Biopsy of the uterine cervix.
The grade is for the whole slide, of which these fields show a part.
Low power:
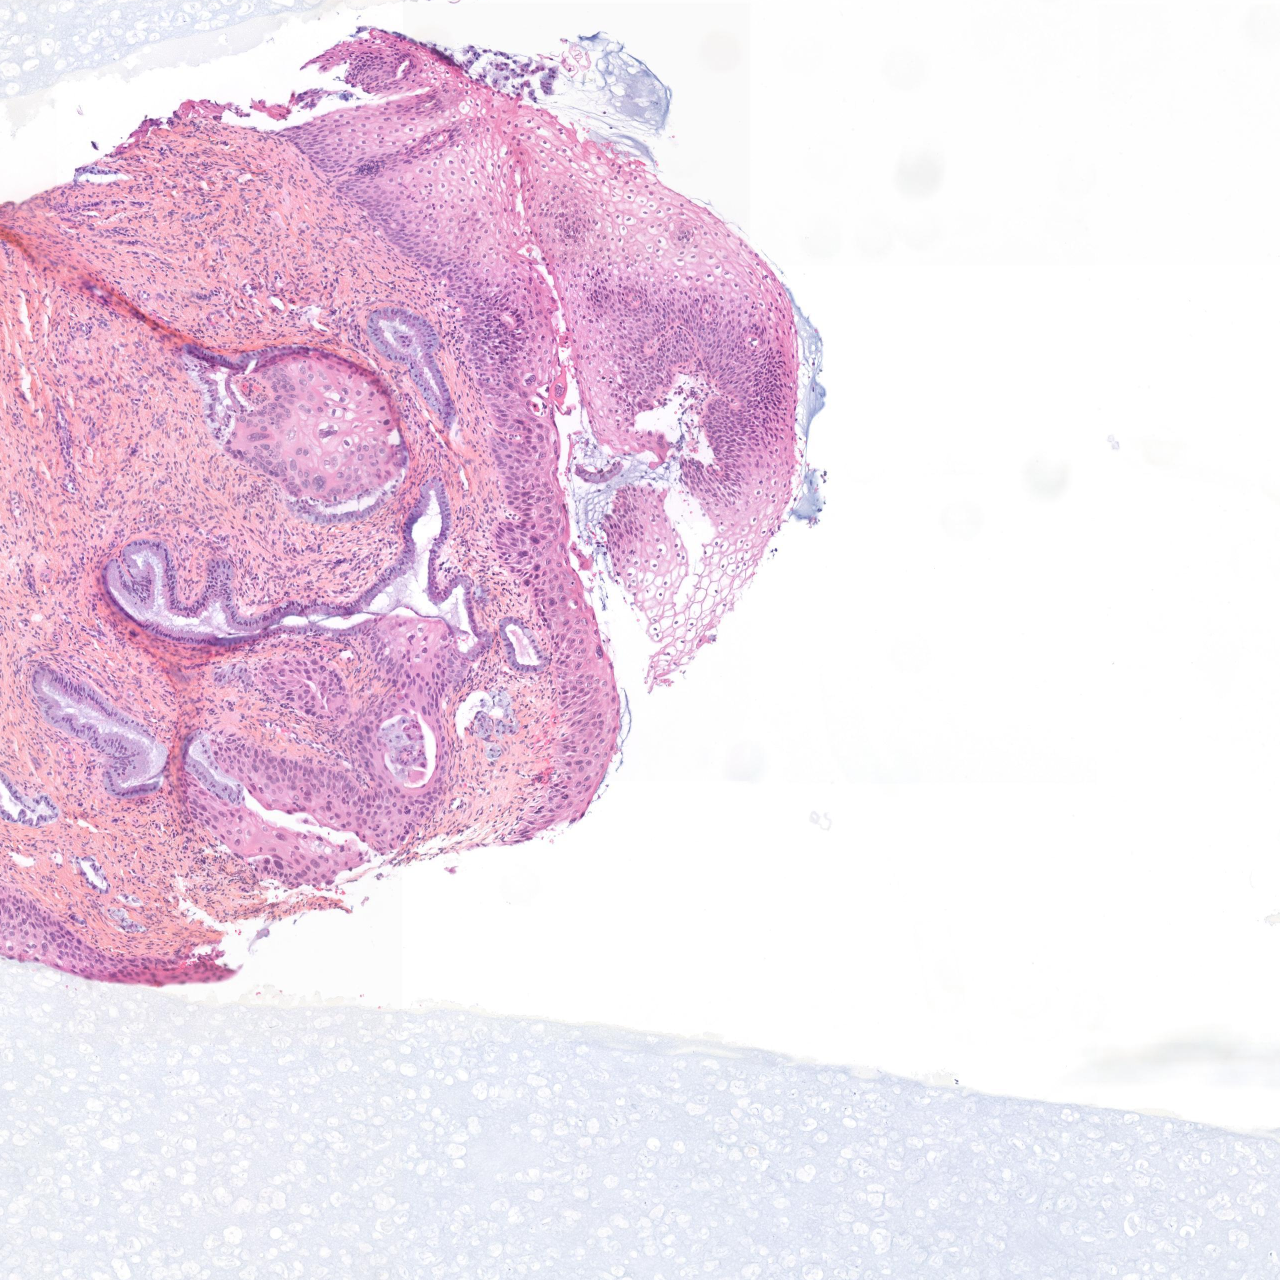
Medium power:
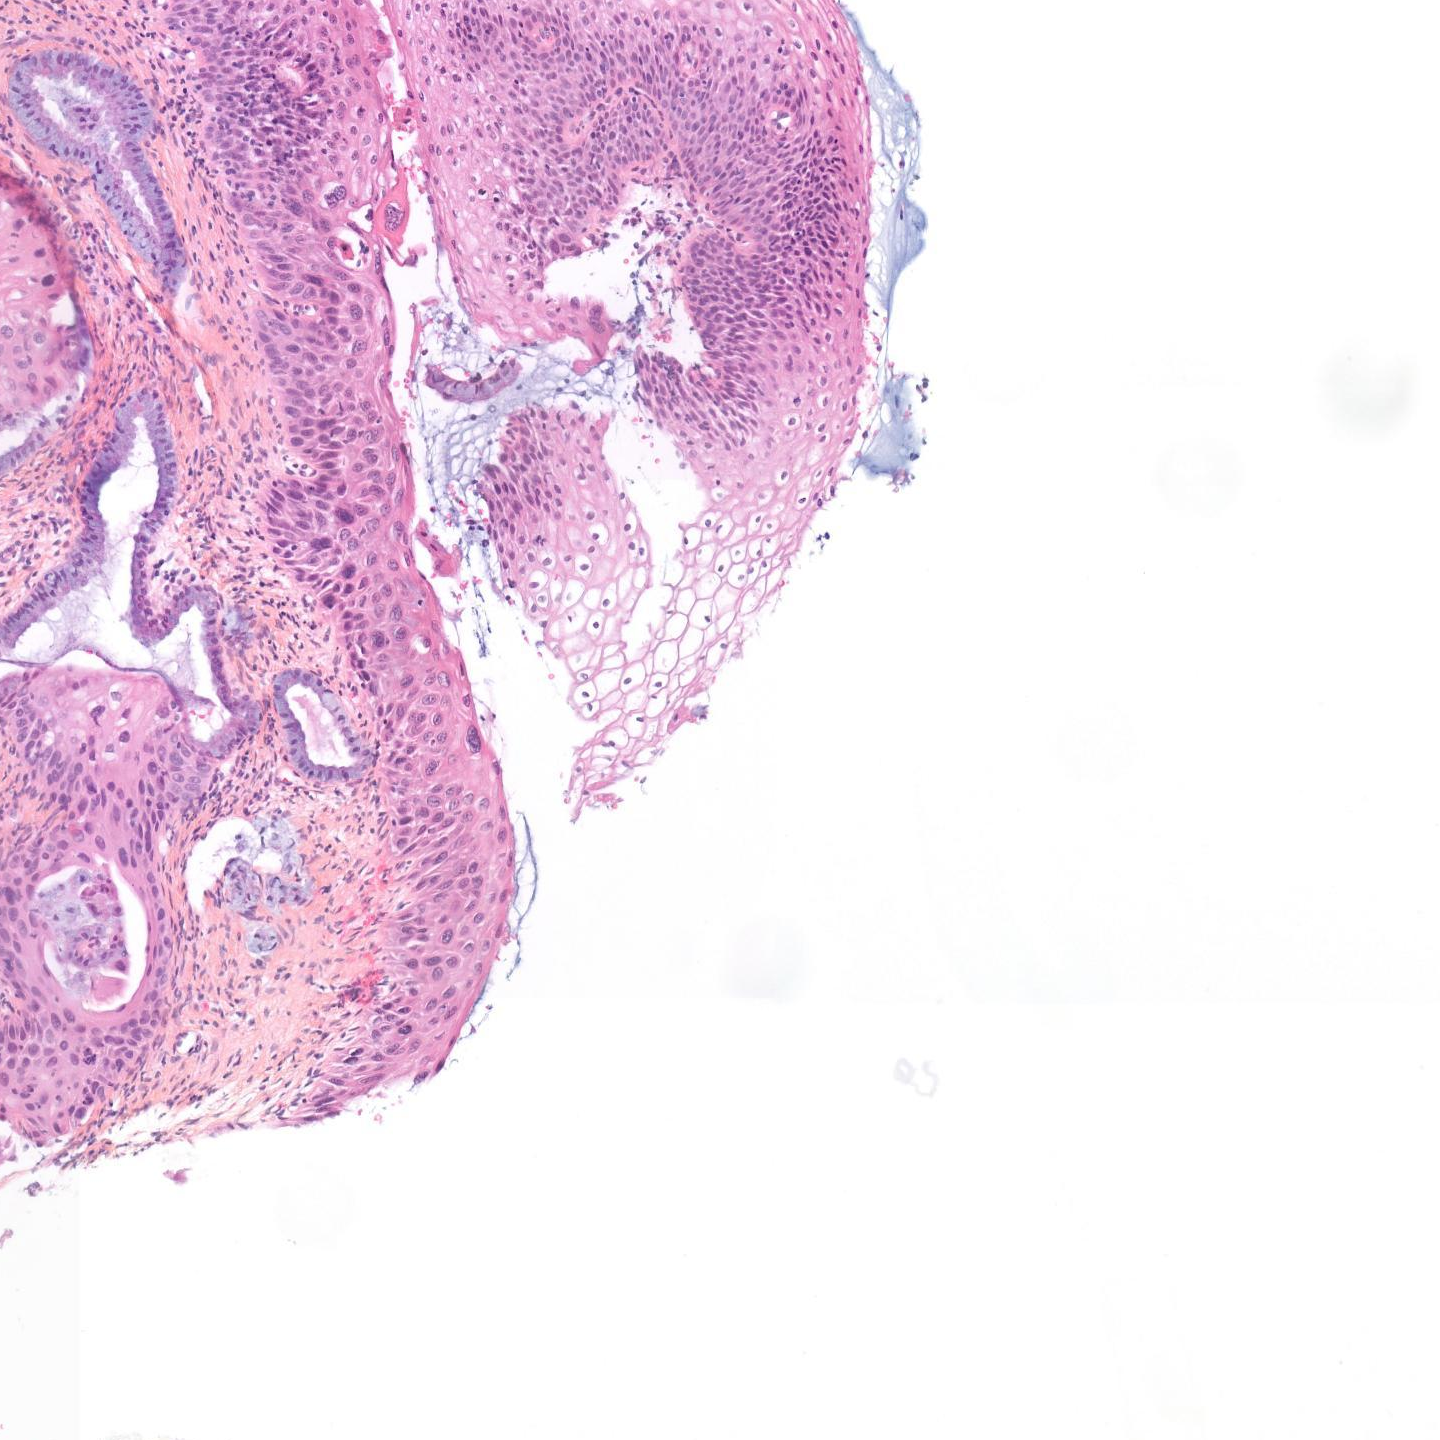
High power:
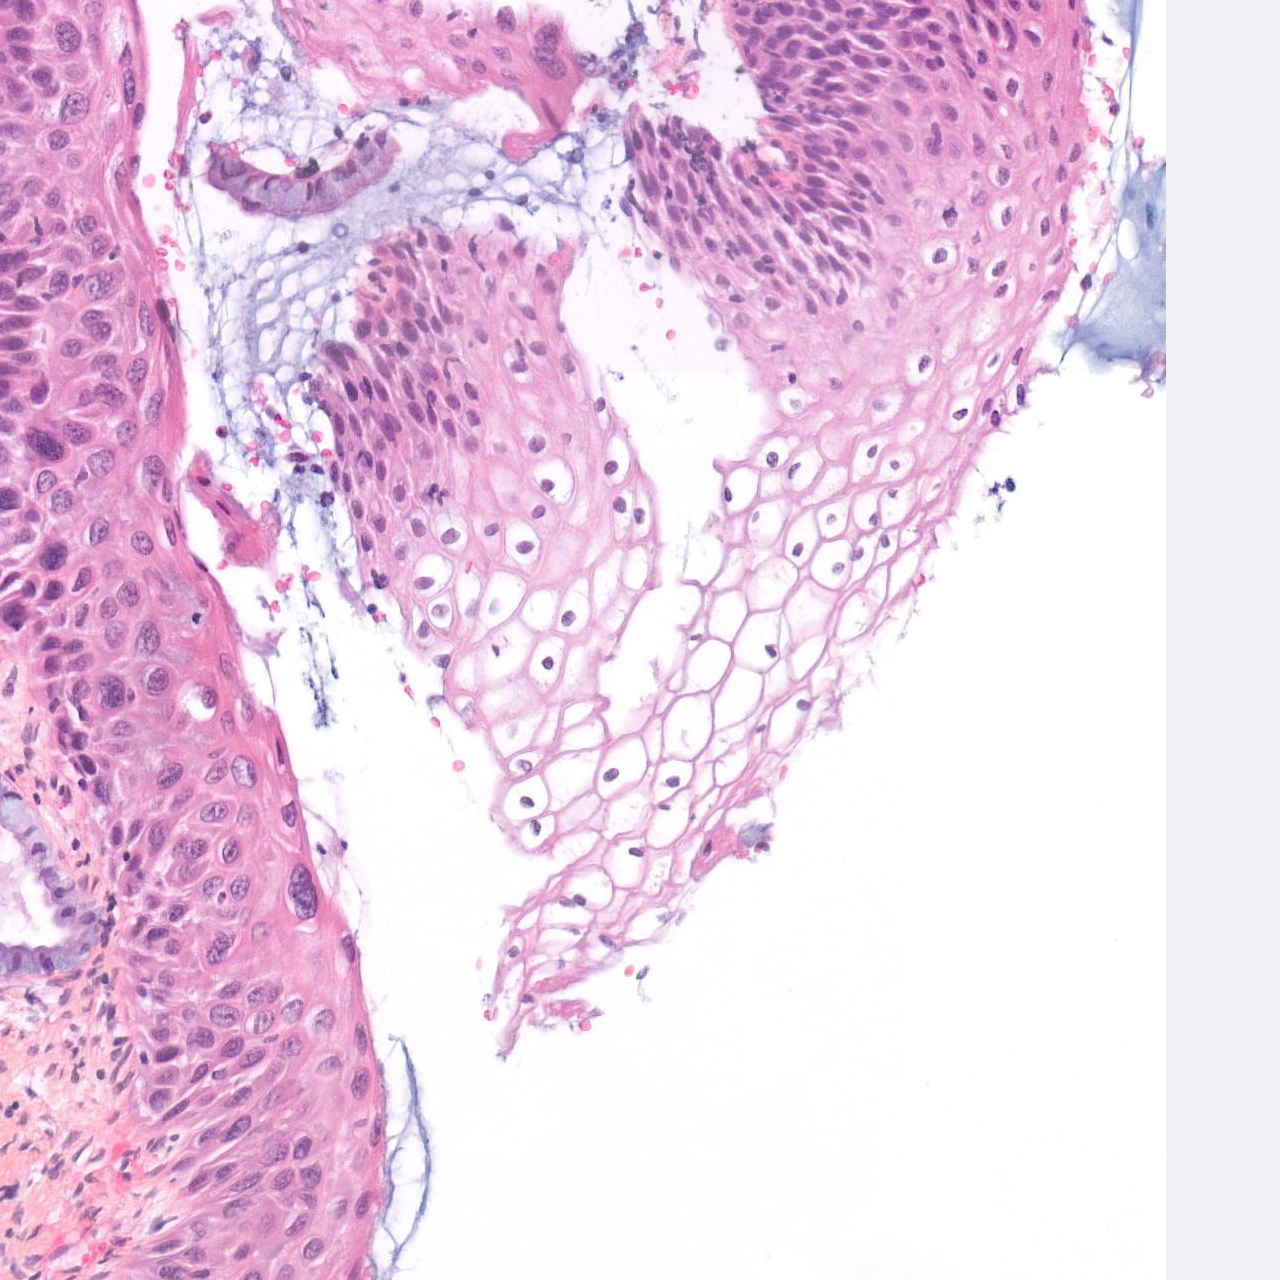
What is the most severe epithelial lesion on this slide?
Most severe finding on the slide: LSIL (low-grade squamous intraepithelial lesion).